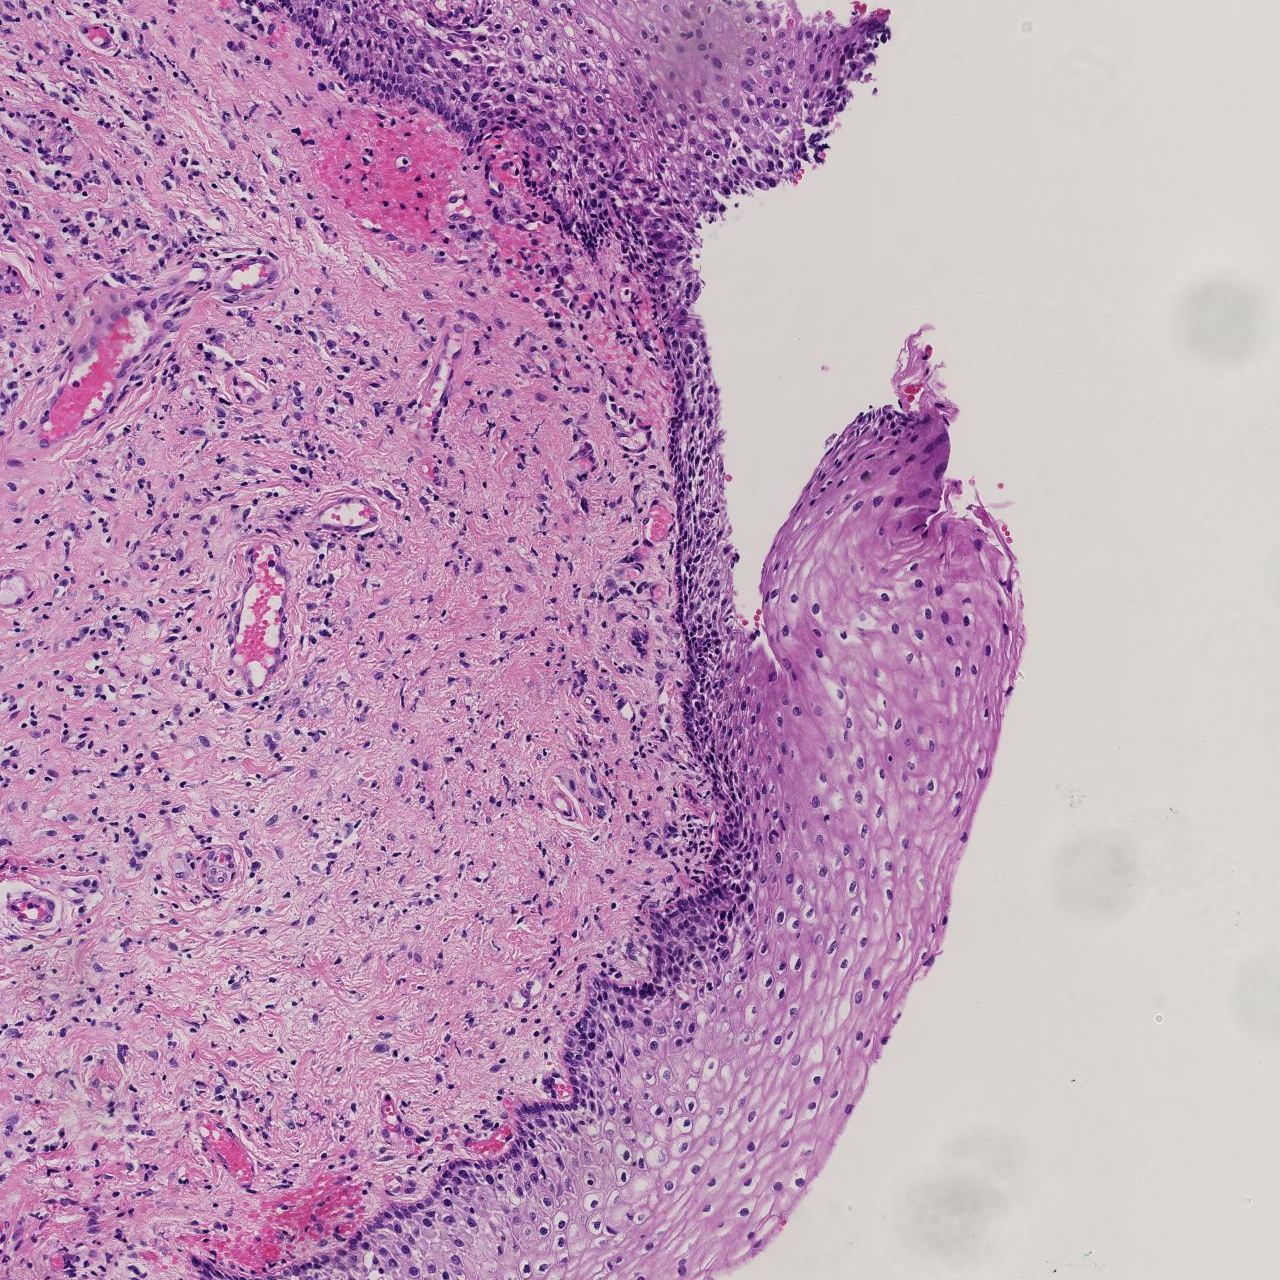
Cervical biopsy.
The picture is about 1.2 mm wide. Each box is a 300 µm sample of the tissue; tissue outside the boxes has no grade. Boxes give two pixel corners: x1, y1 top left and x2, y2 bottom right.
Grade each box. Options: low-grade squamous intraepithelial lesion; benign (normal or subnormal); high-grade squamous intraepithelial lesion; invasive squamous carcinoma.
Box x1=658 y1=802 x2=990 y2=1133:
Benign (normal or subnormal).